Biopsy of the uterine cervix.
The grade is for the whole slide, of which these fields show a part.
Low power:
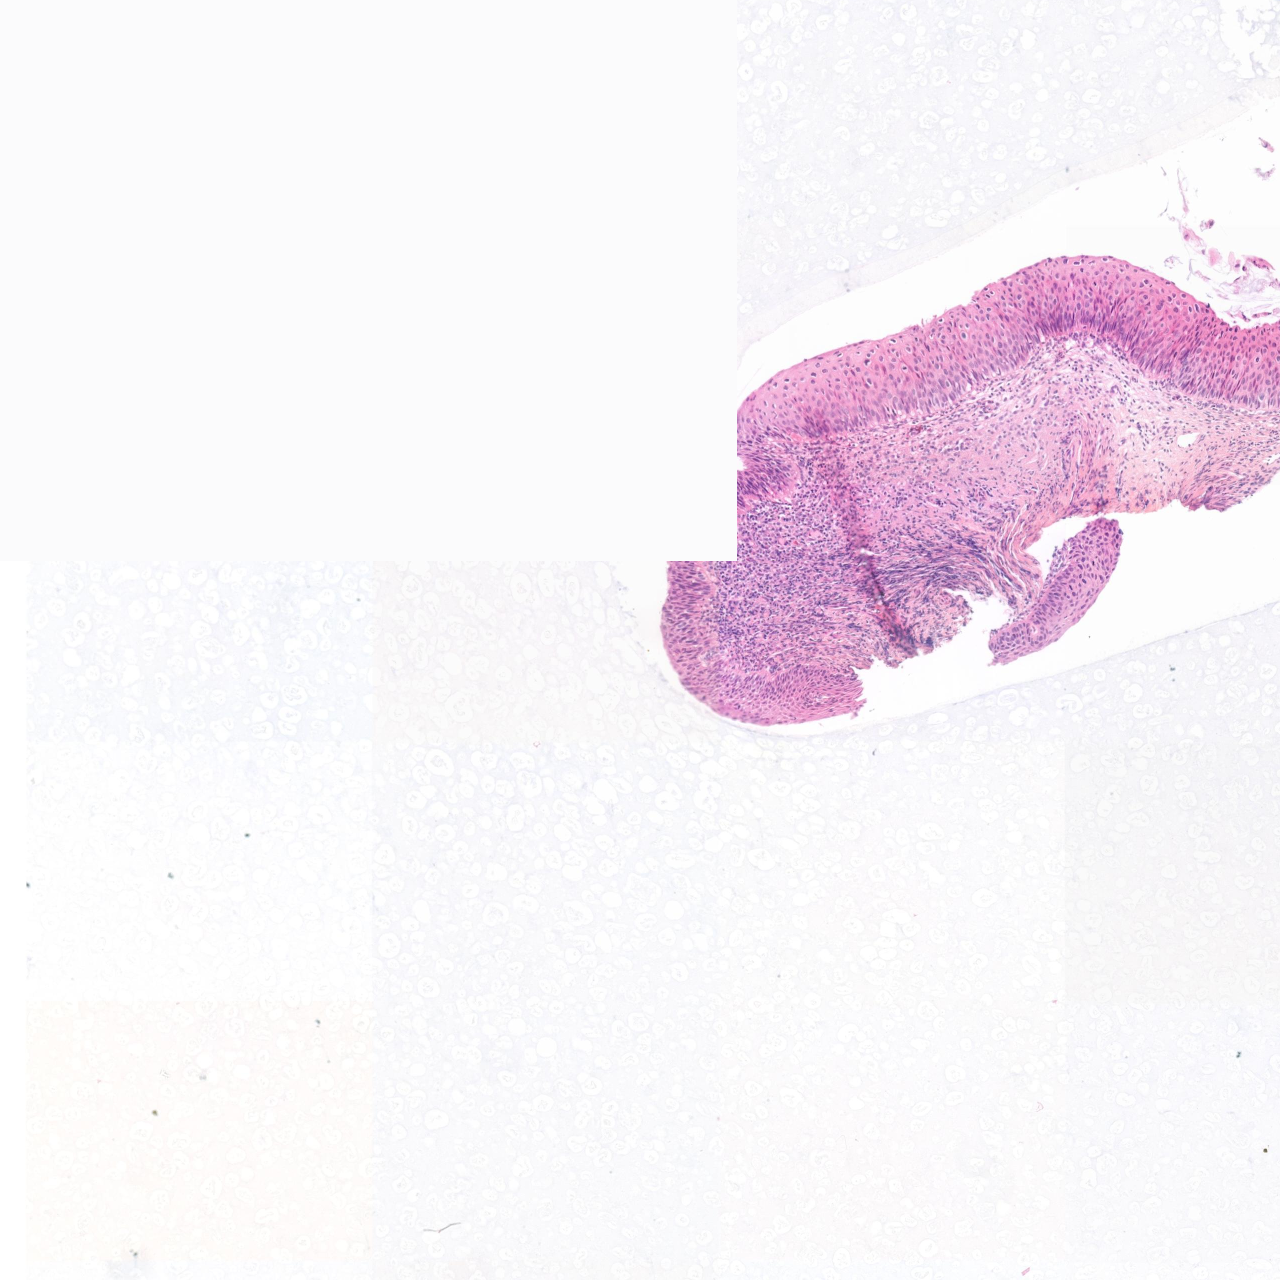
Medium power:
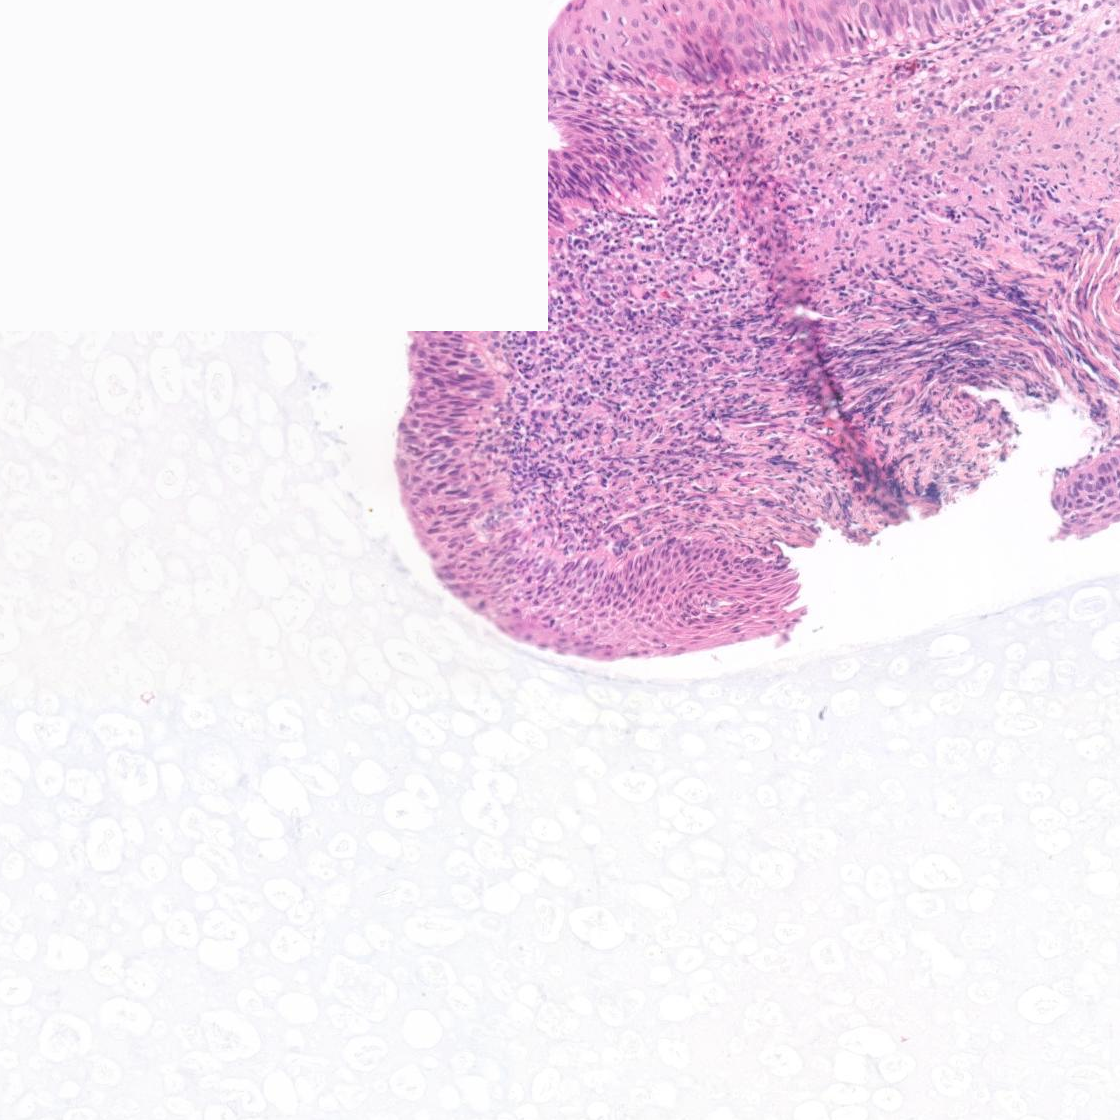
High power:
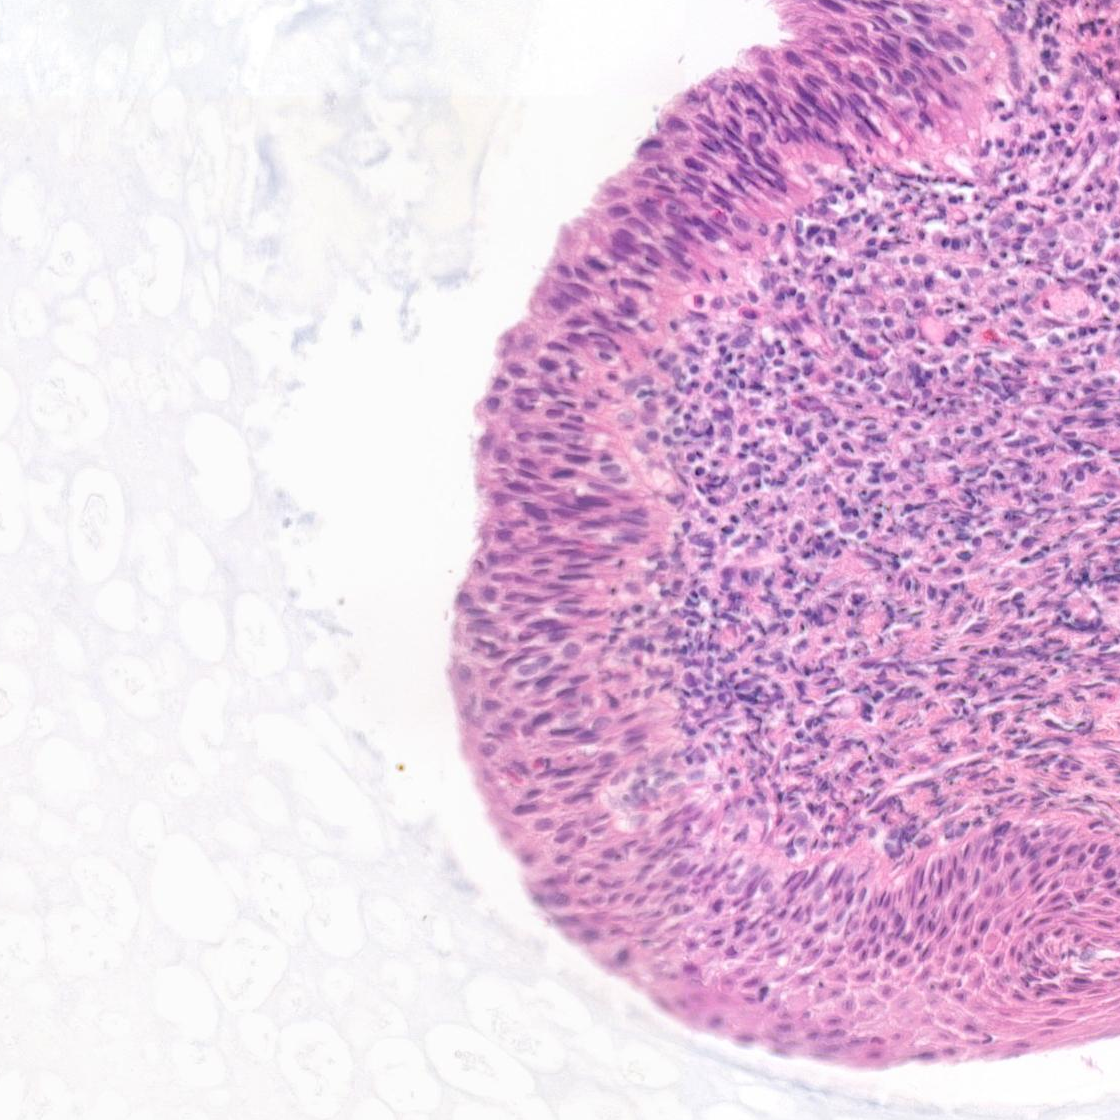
HSIL (high-grade squamous intraepithelial lesion).